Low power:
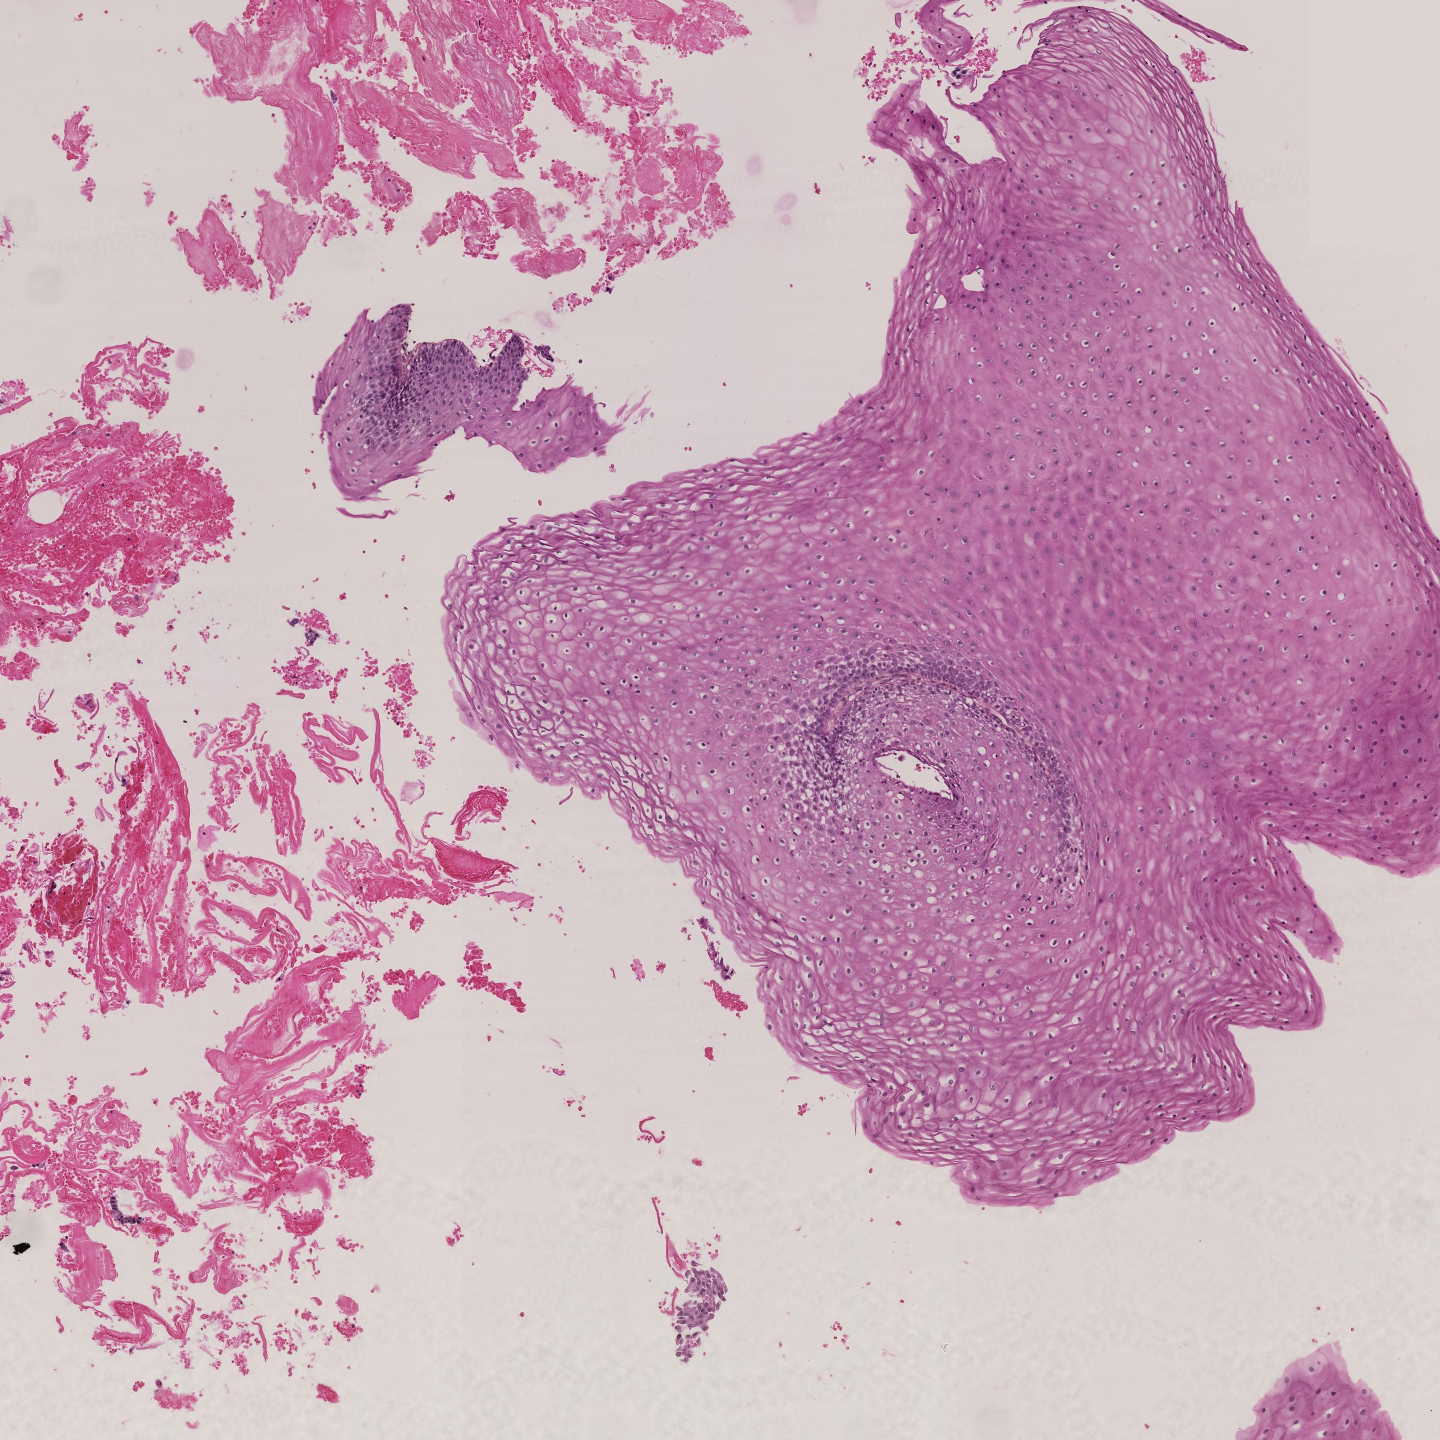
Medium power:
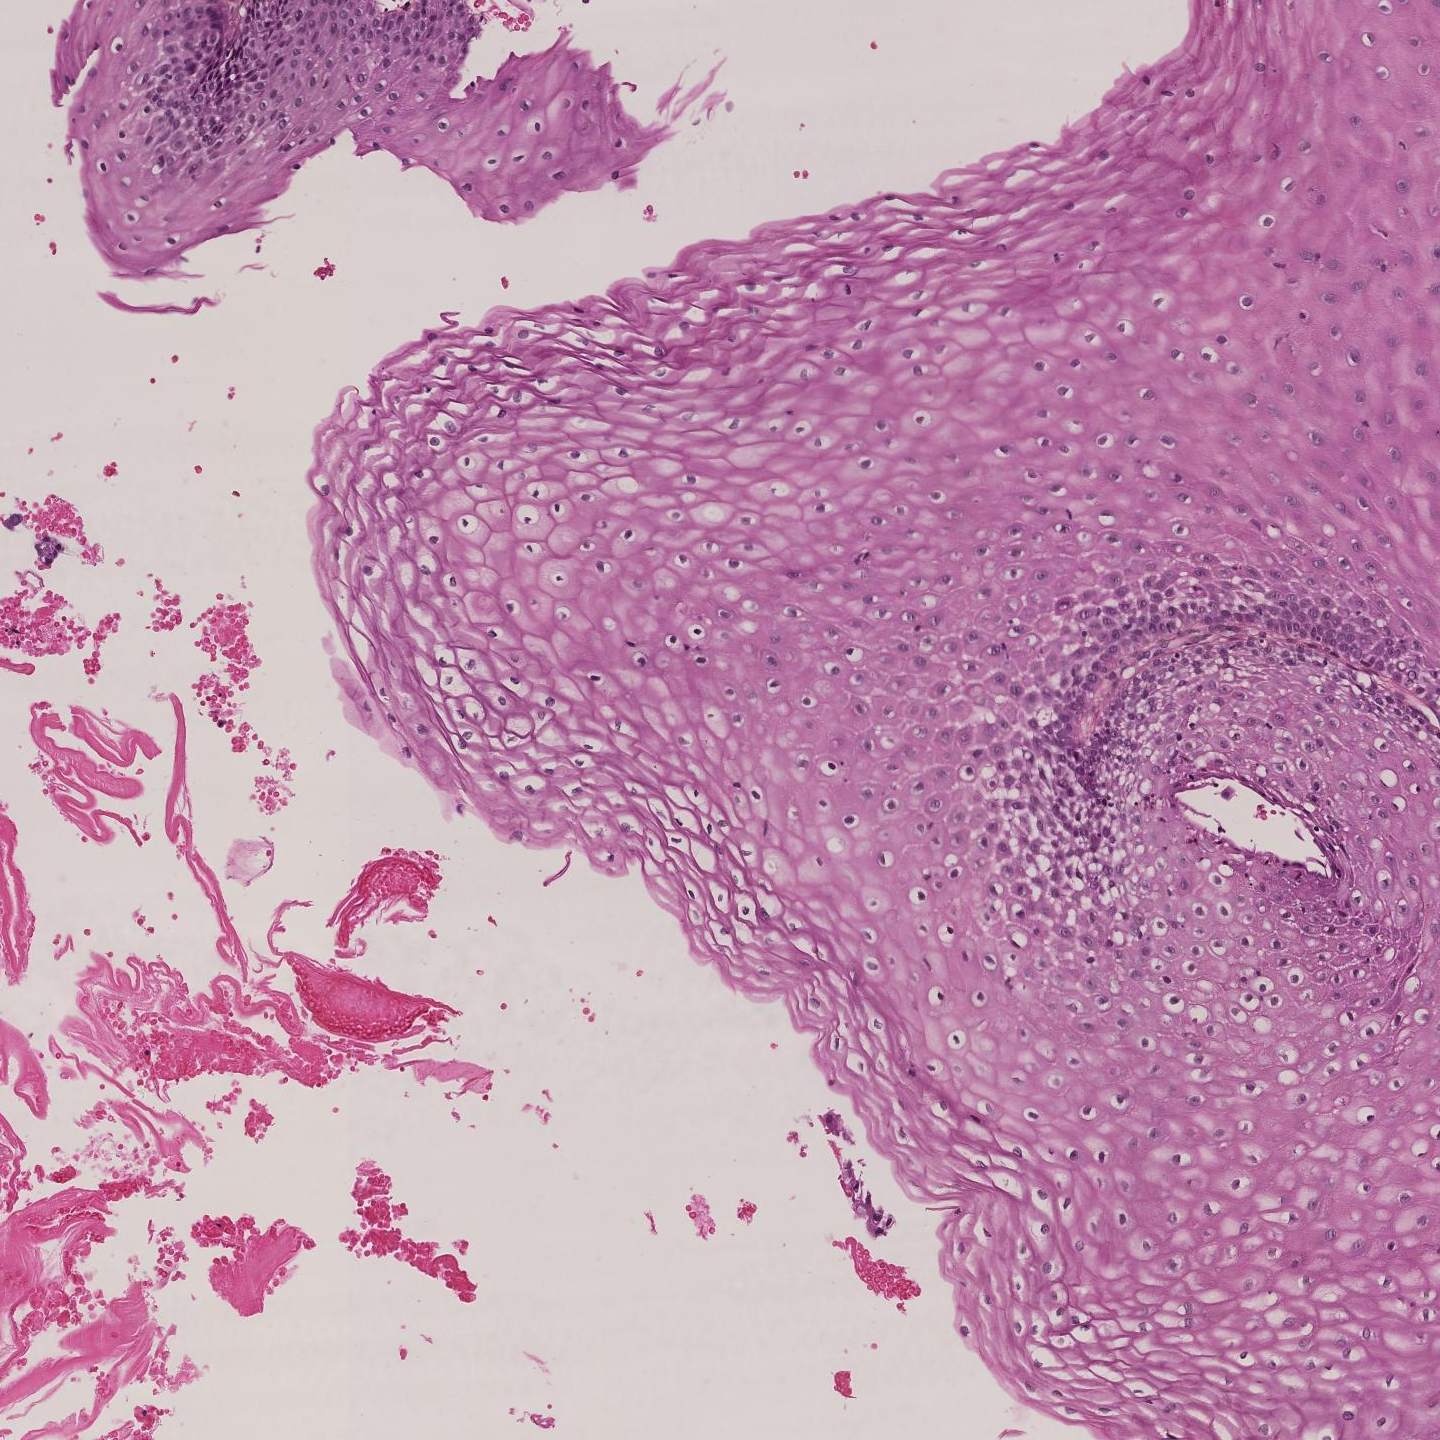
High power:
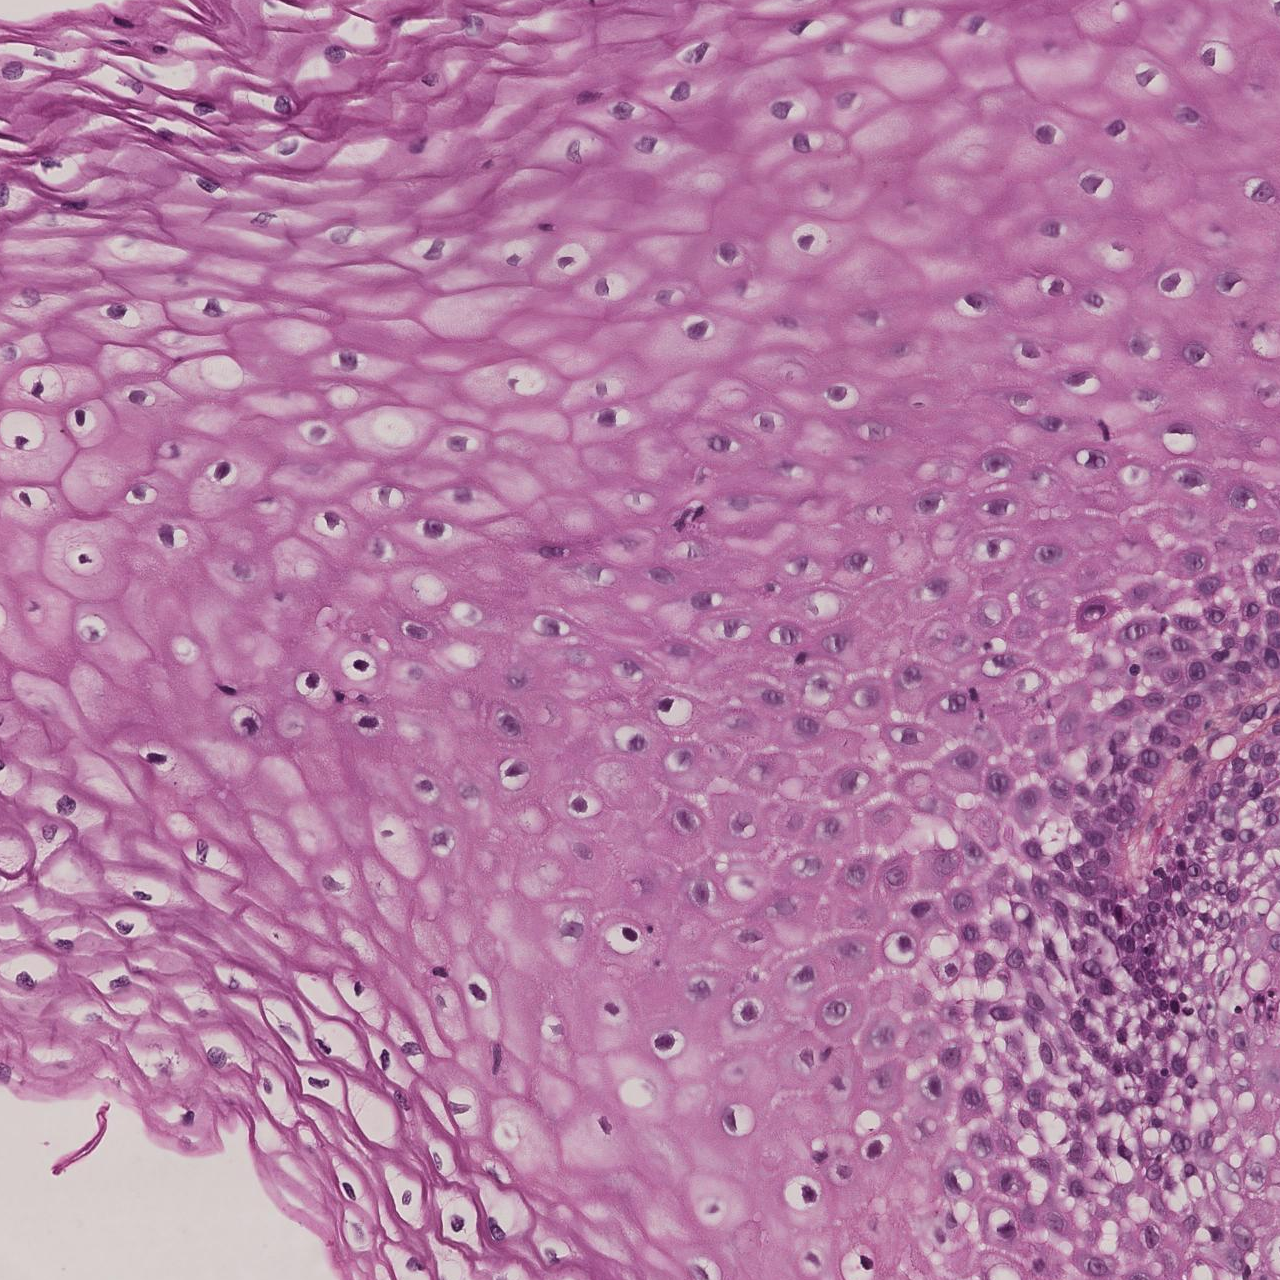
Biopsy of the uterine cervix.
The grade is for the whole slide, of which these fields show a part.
Slide grade: benign (normal or subnormal).